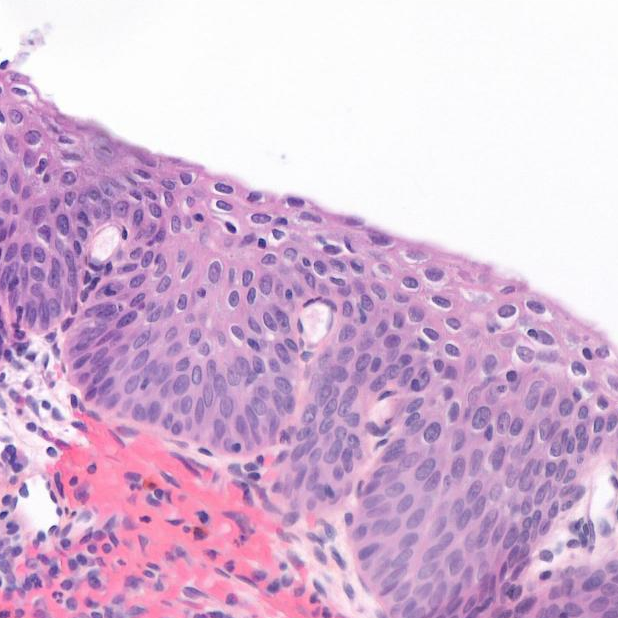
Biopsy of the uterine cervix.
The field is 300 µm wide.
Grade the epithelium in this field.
Low-grade squamous intraepithelial lesion.